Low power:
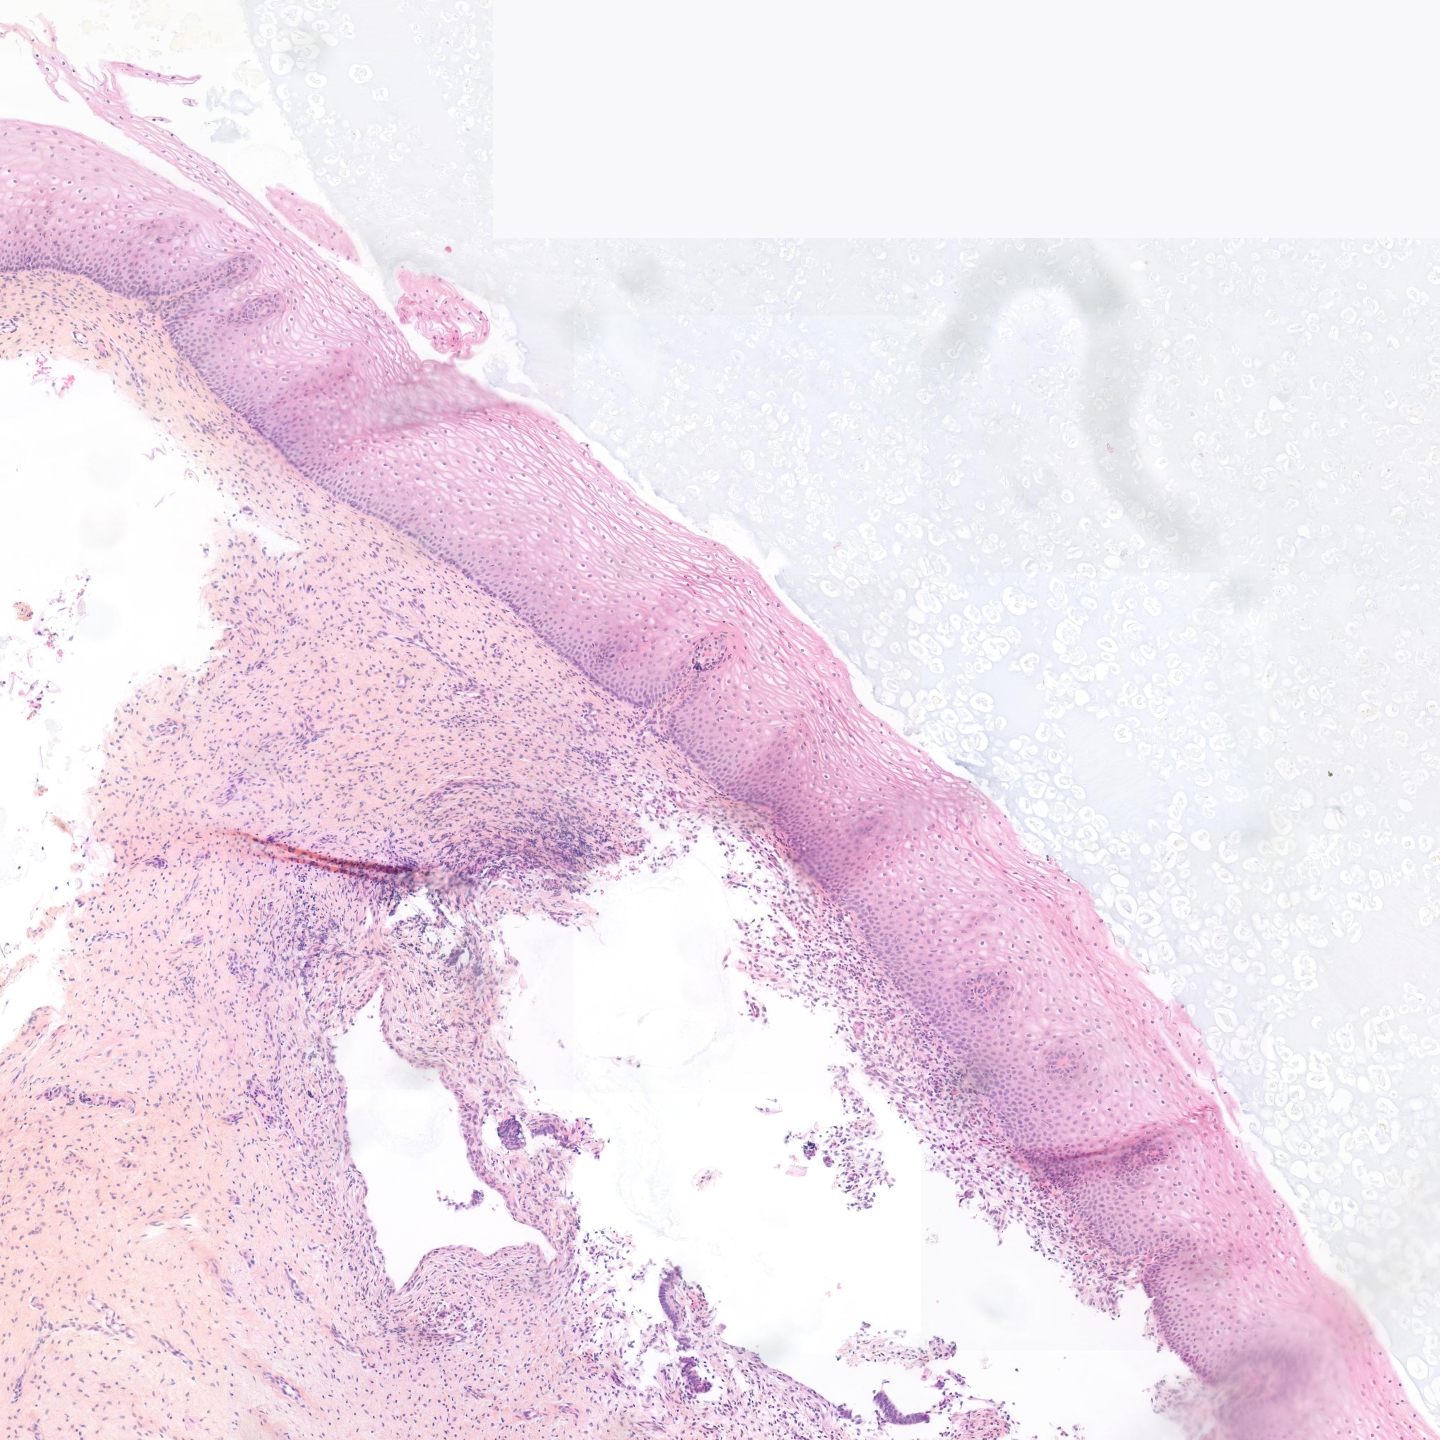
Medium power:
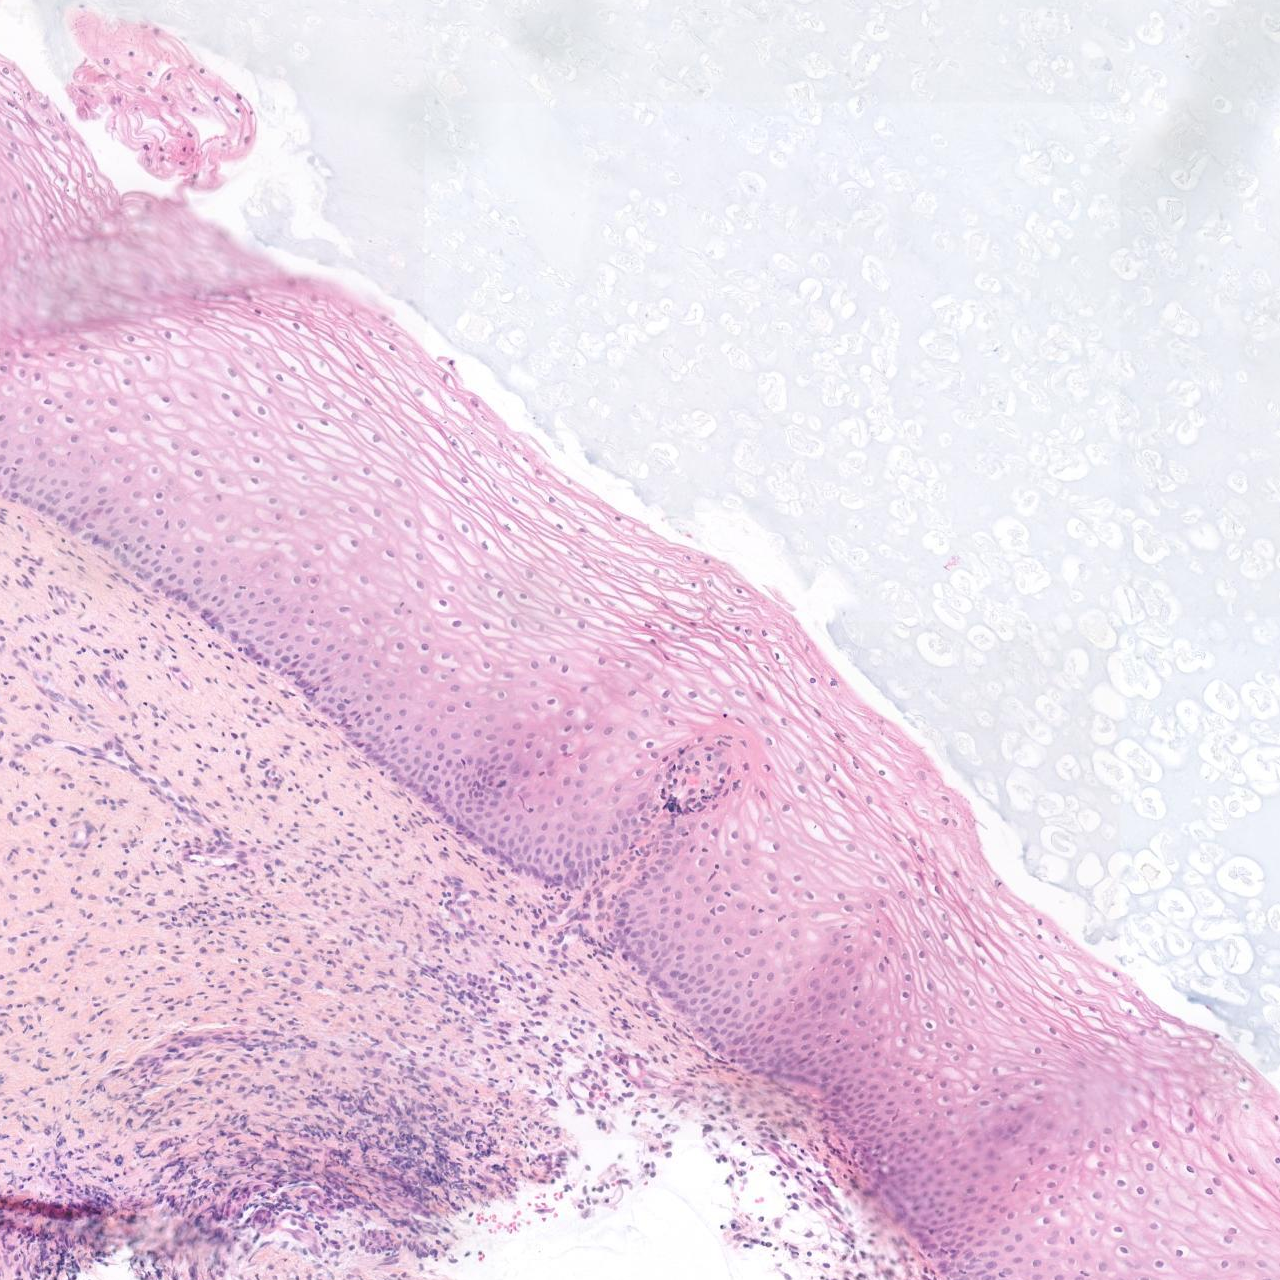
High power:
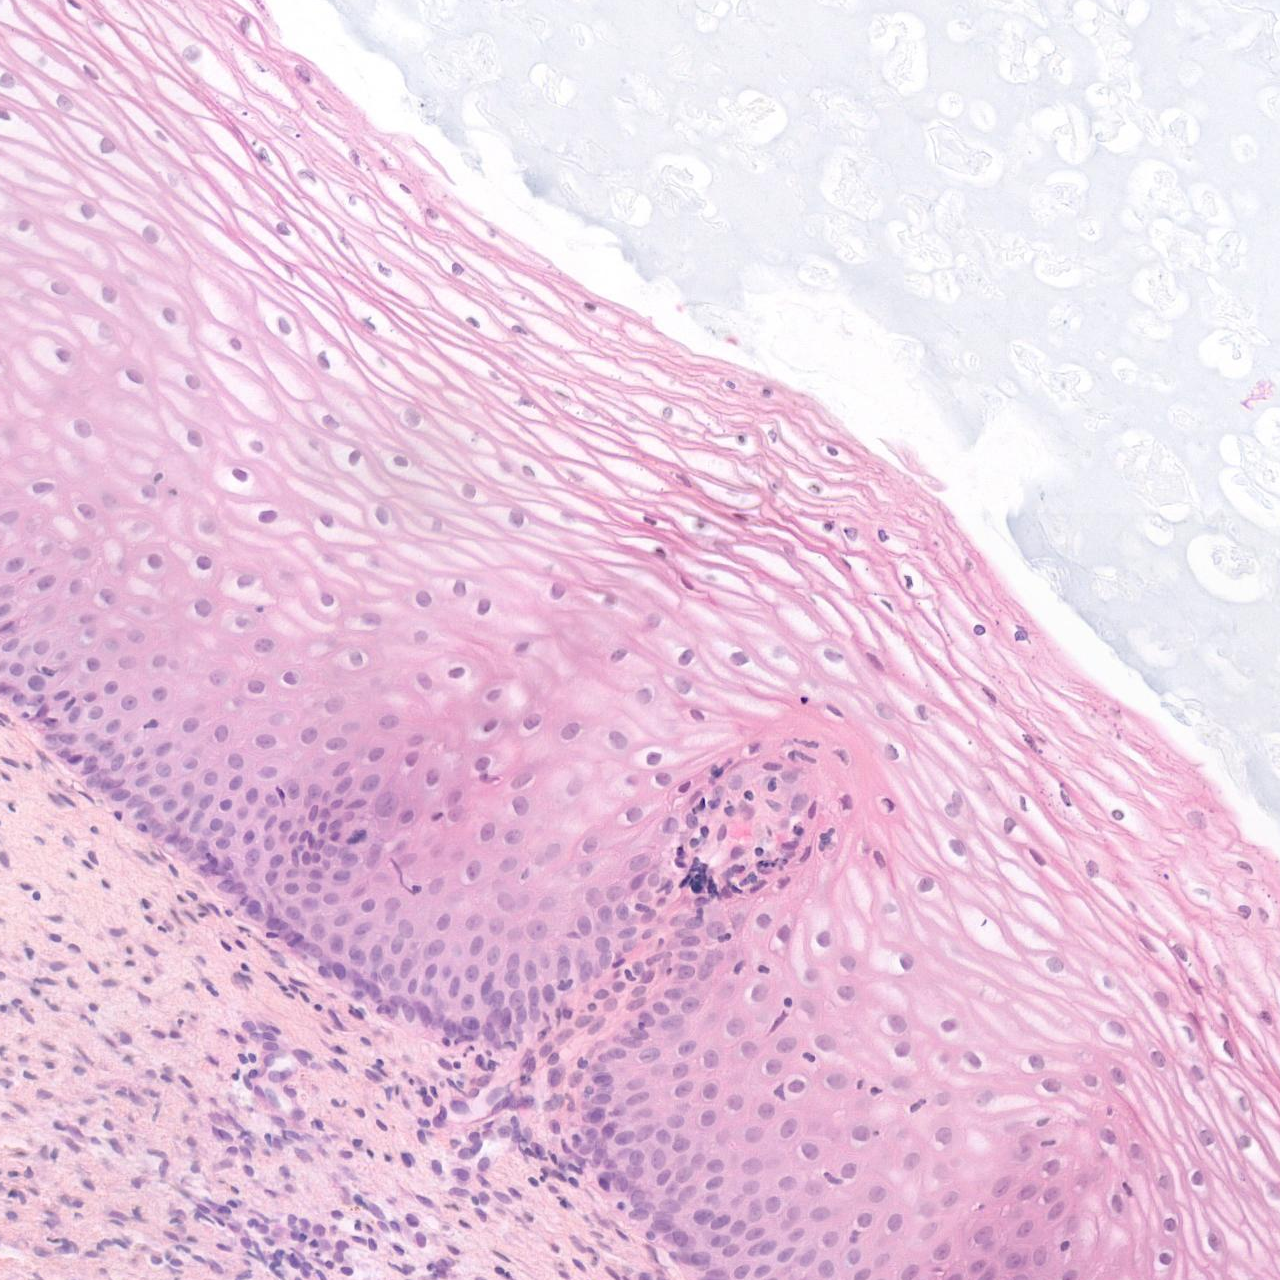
Cervical biopsy.
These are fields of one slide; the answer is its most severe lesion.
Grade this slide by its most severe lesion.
Benign.